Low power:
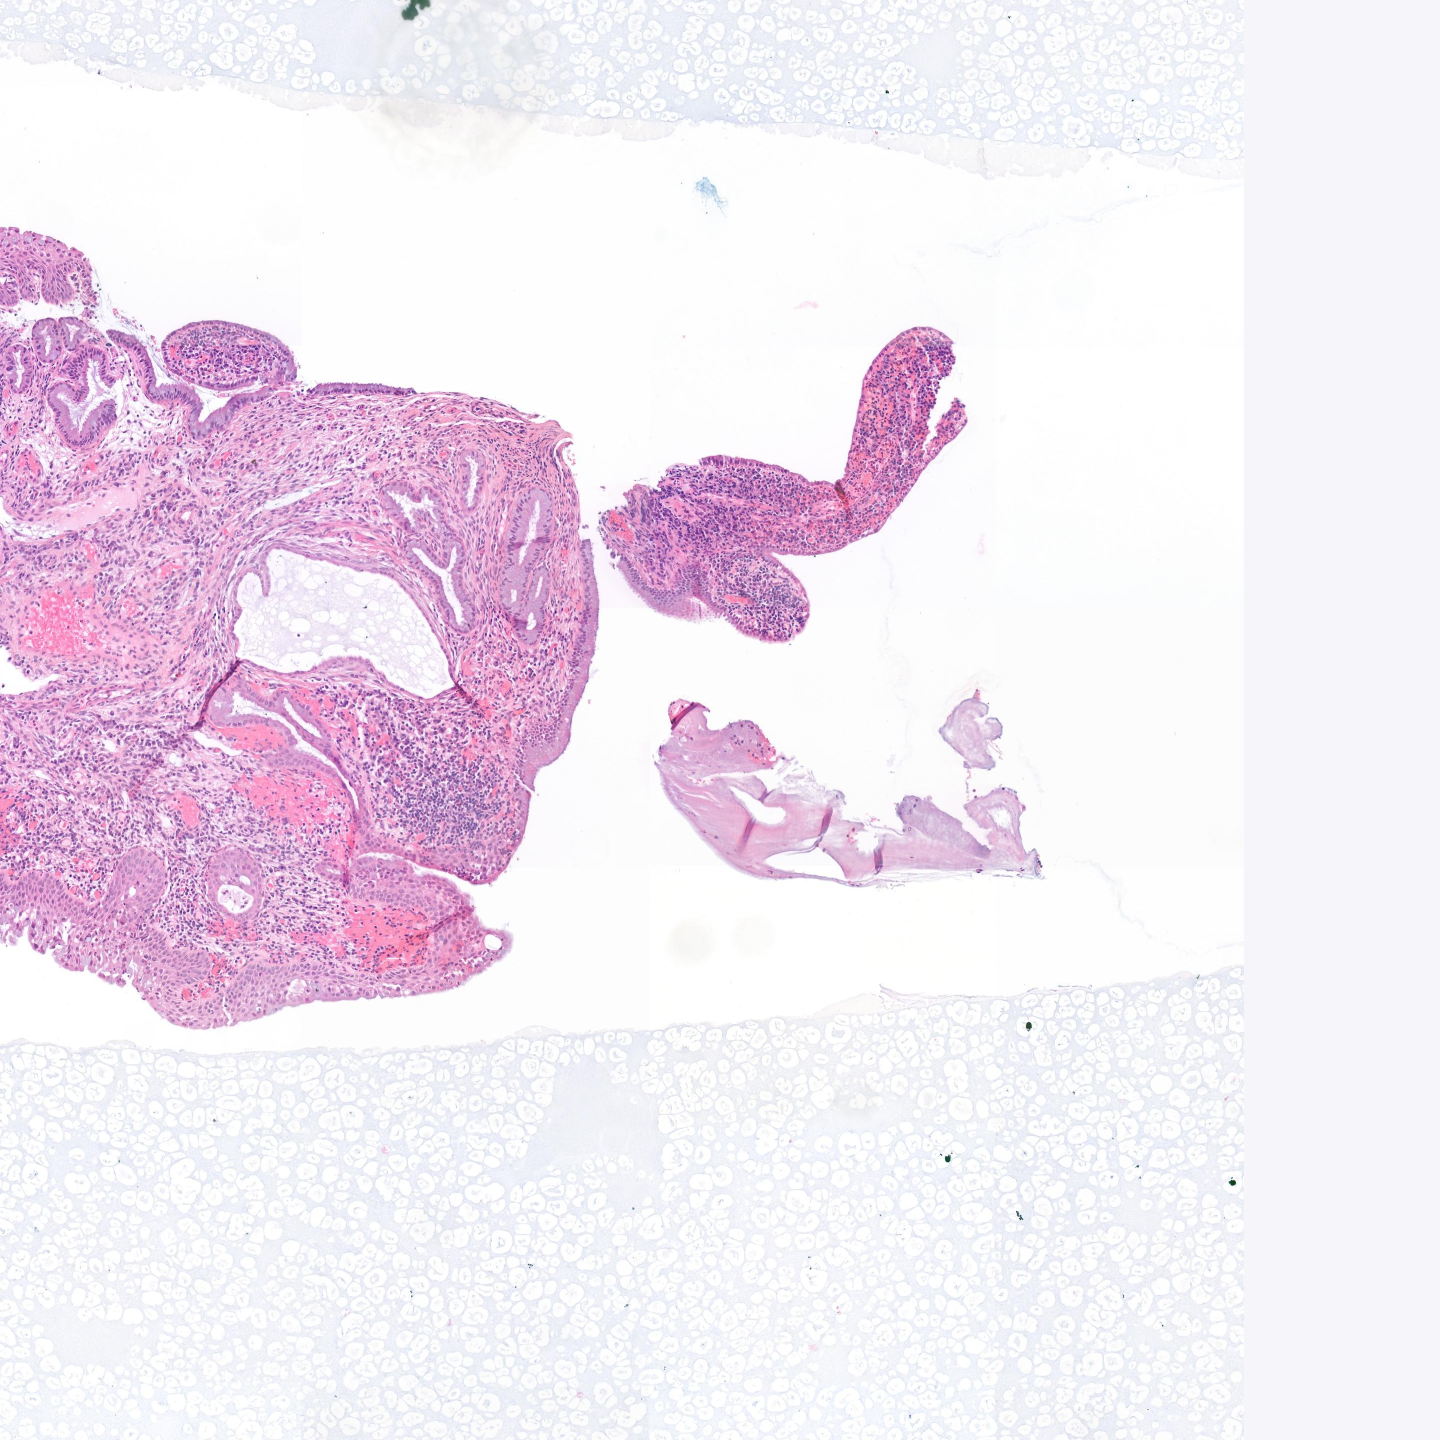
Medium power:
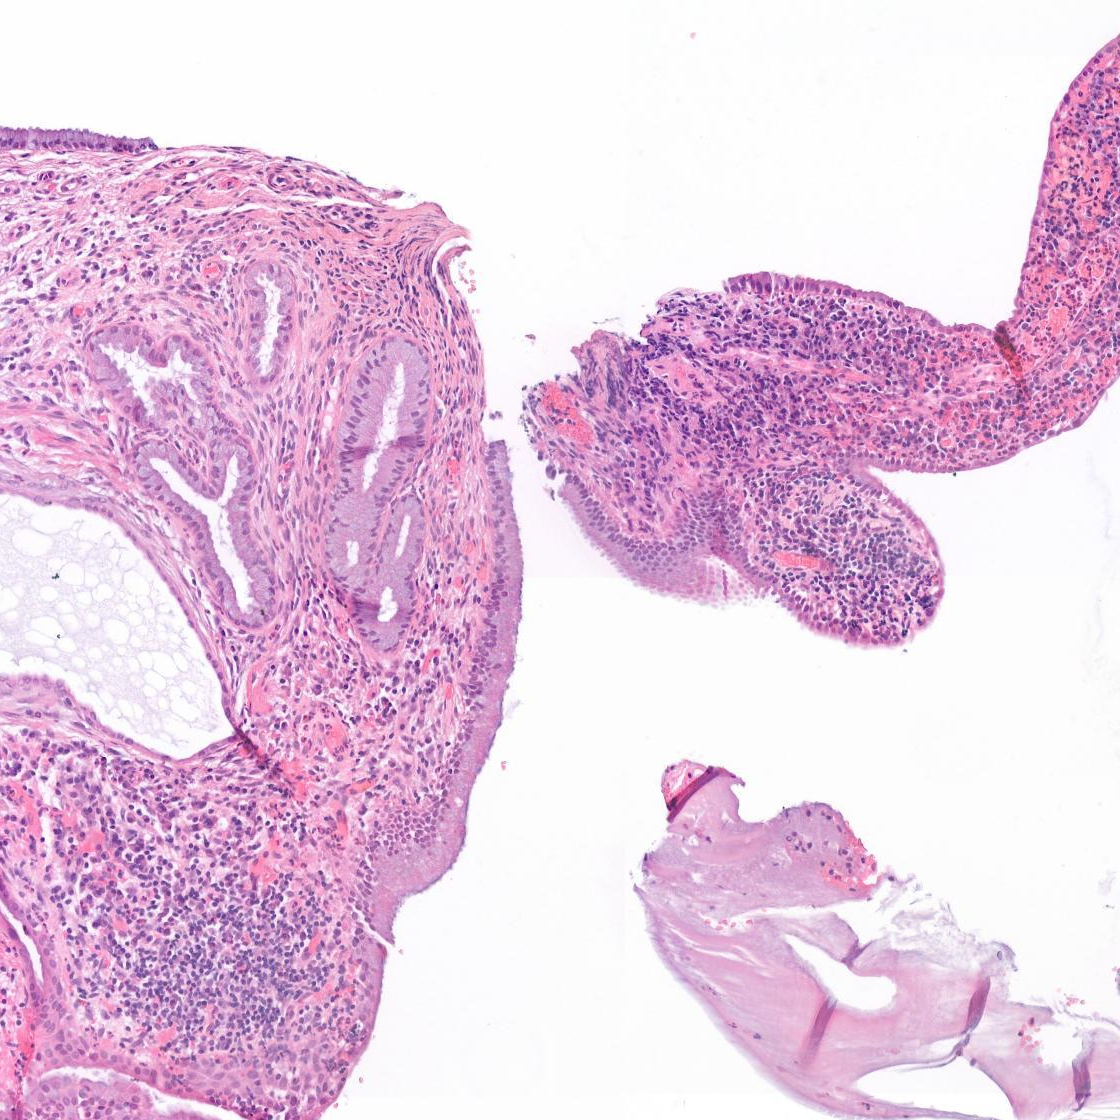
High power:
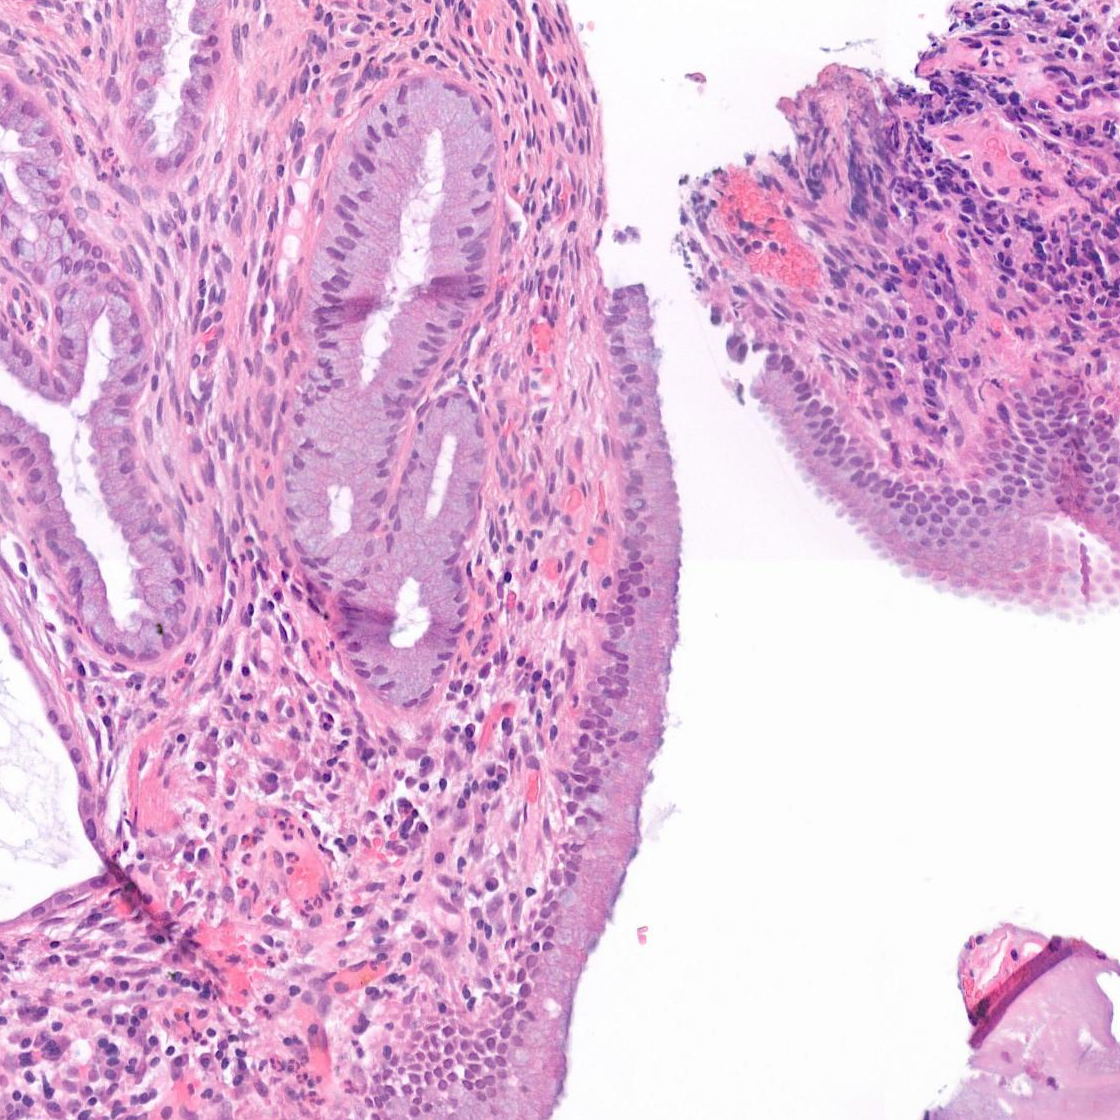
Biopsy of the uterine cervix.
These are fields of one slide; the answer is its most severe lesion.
Slide grade: benign.